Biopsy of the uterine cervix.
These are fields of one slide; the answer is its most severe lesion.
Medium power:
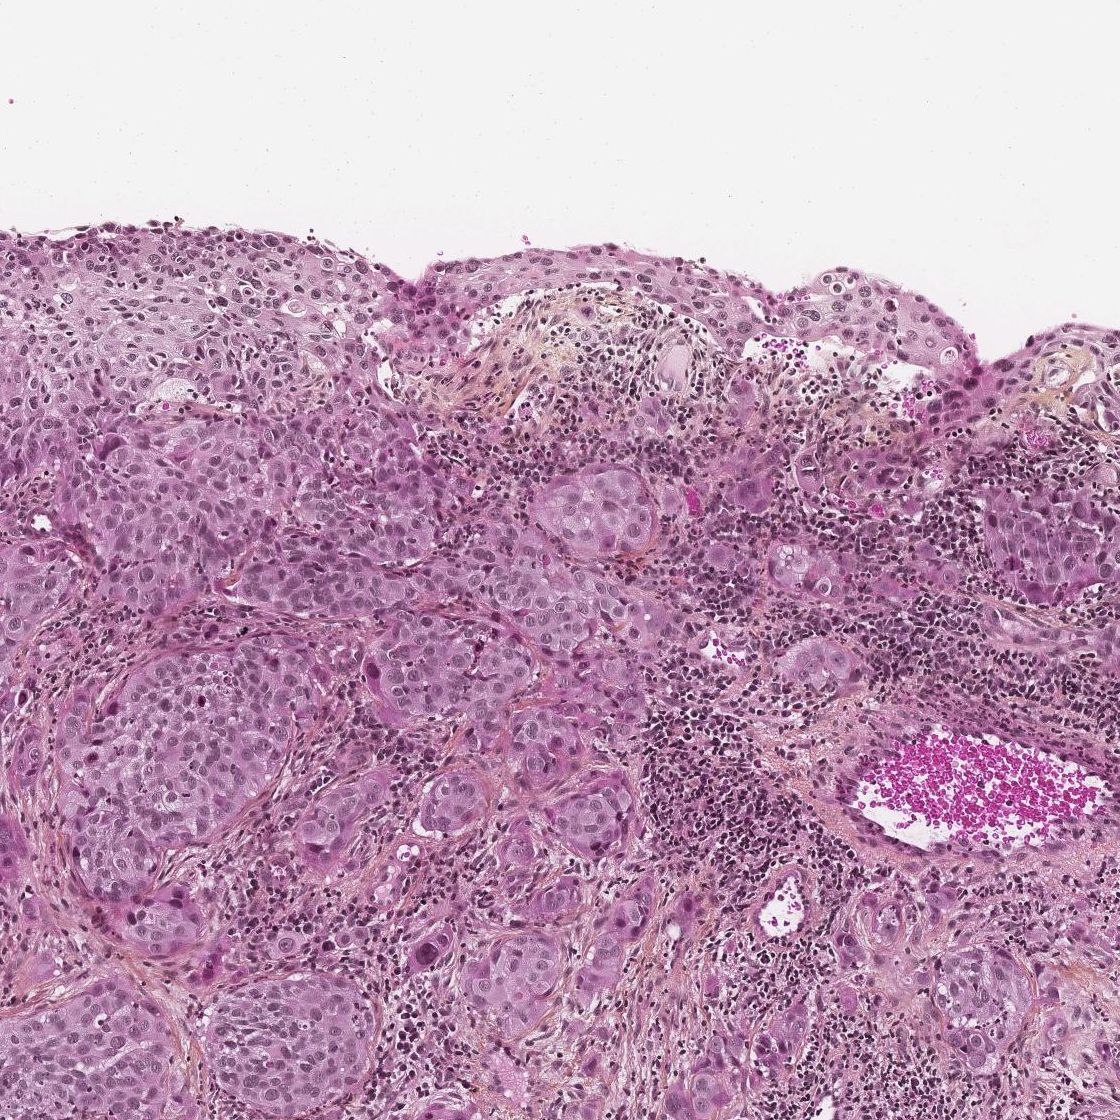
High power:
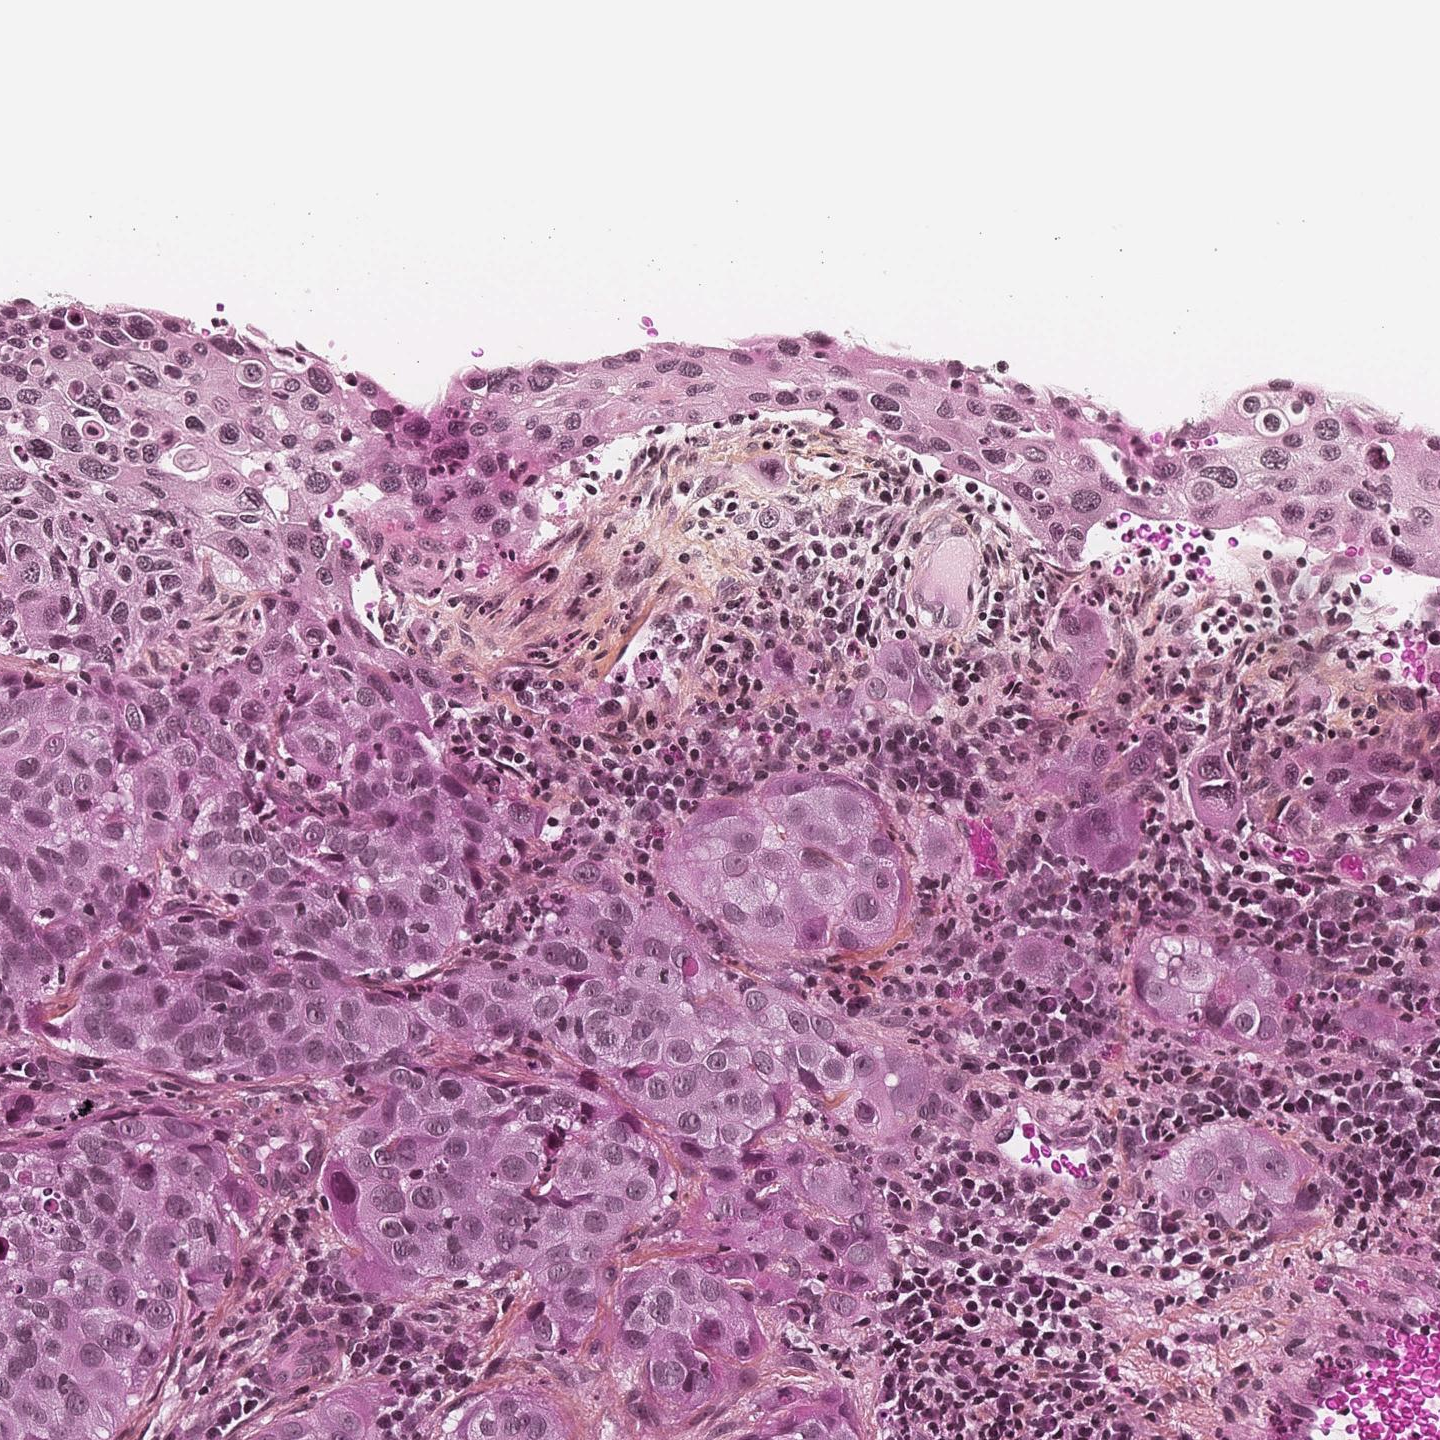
Slide grade: invasive cancer (squamous carcinoma).